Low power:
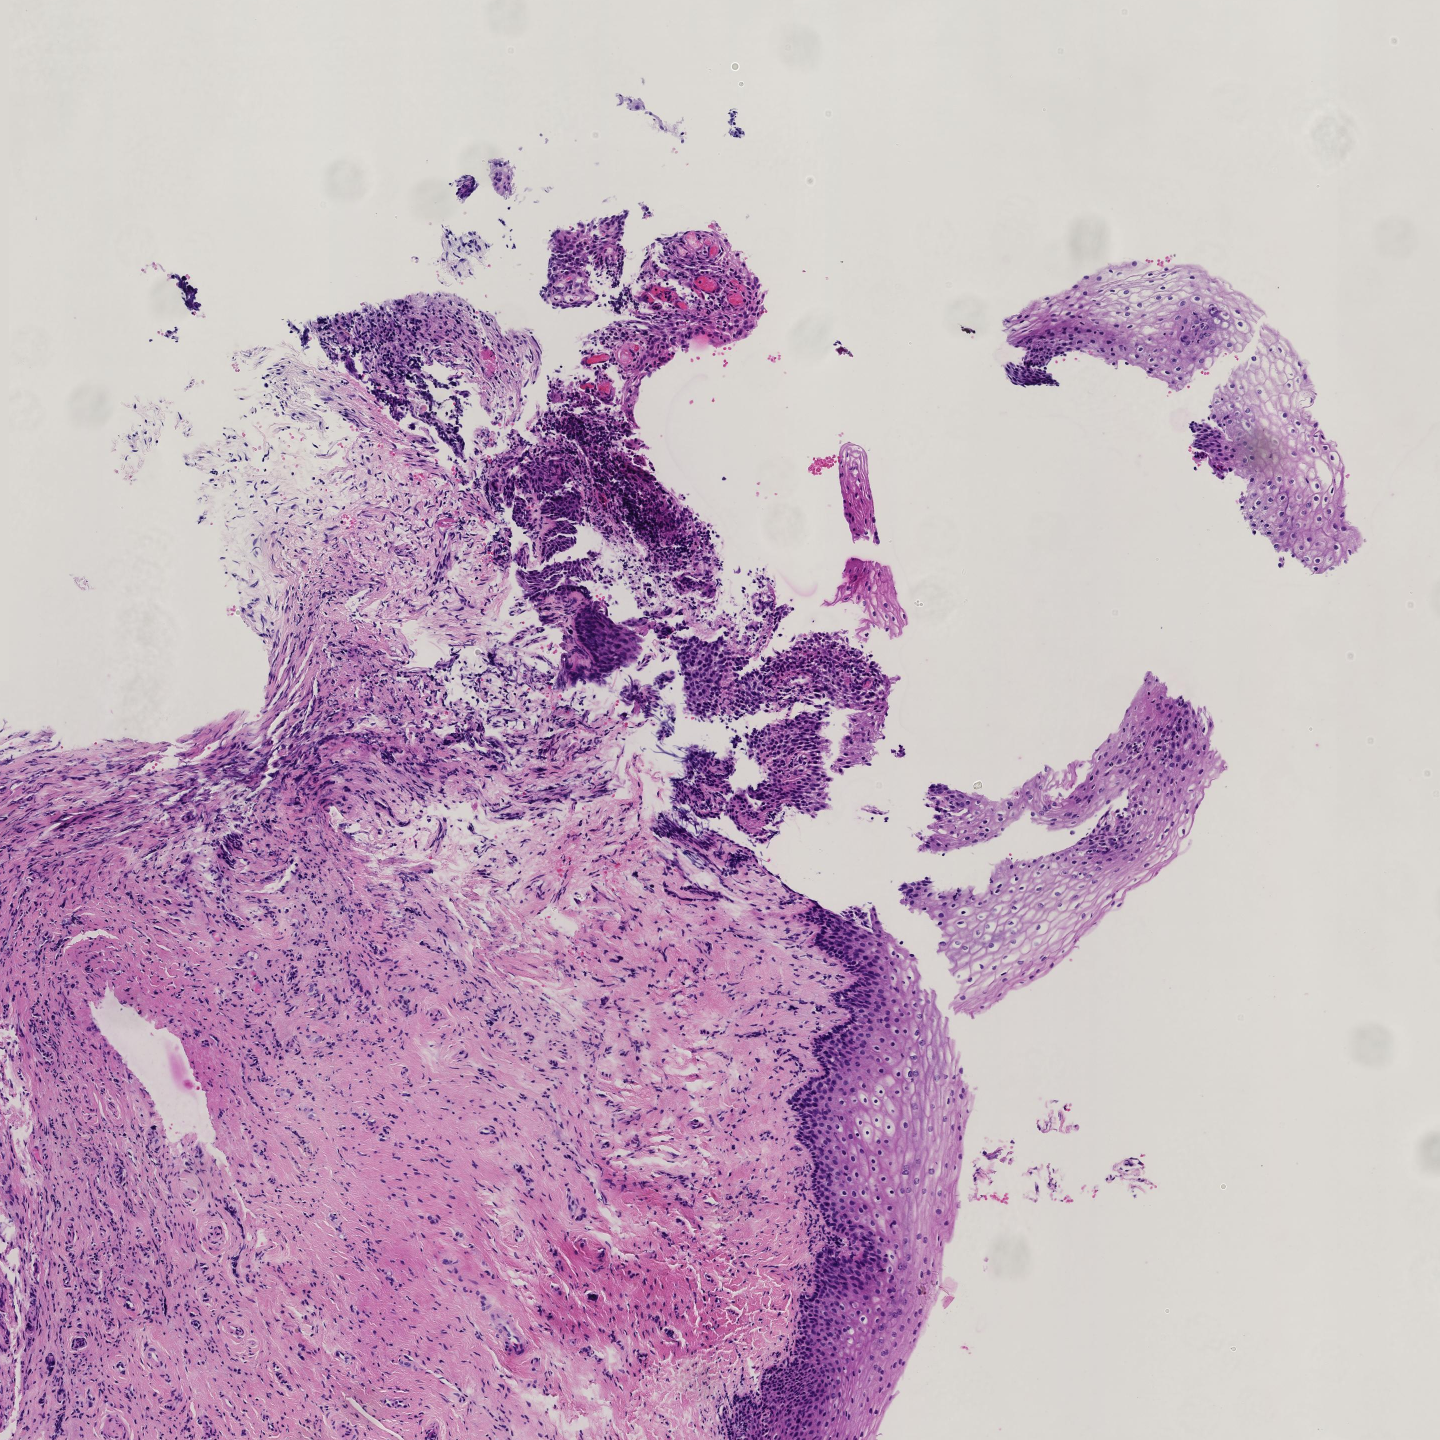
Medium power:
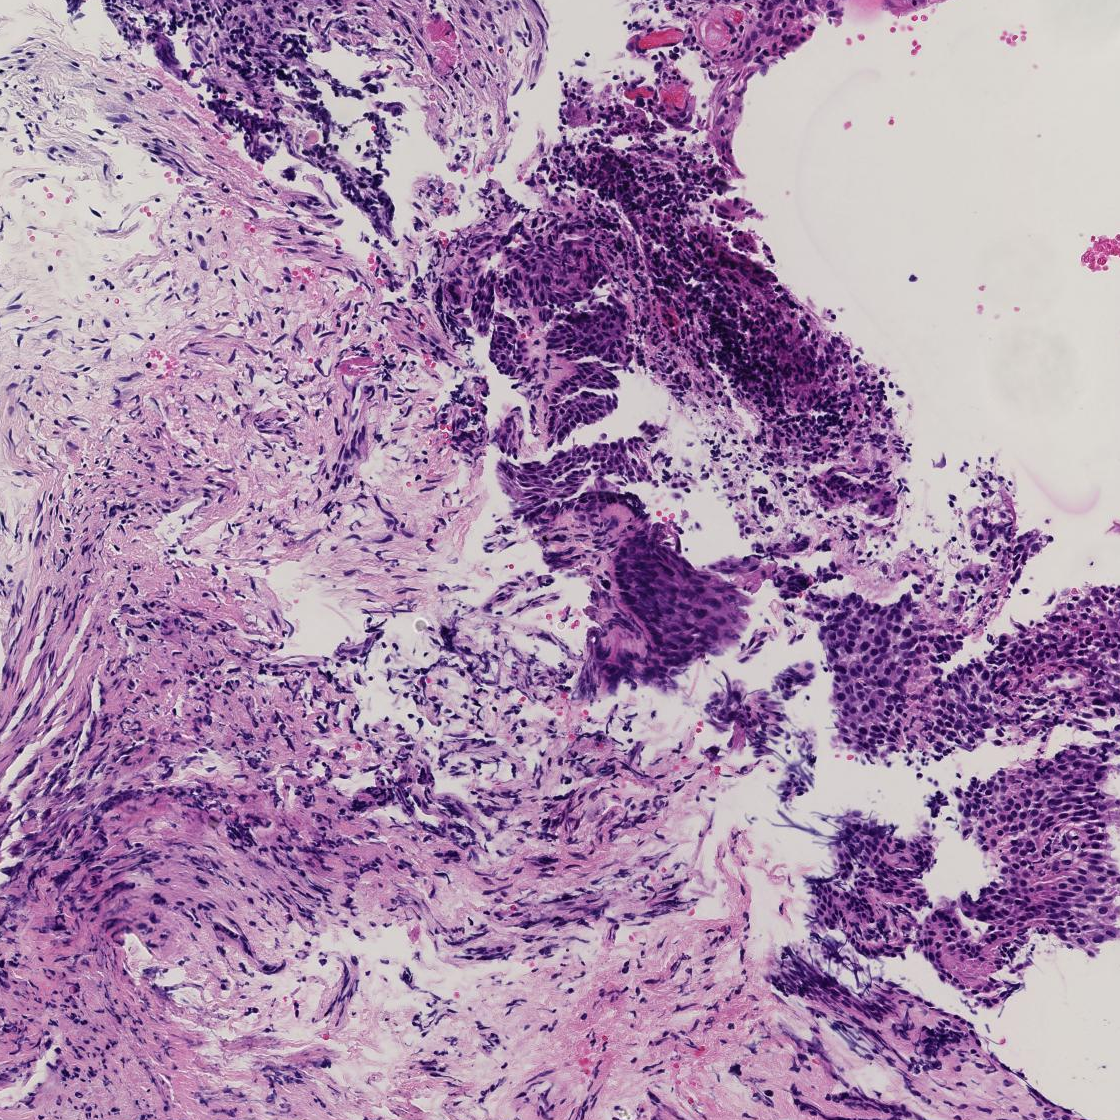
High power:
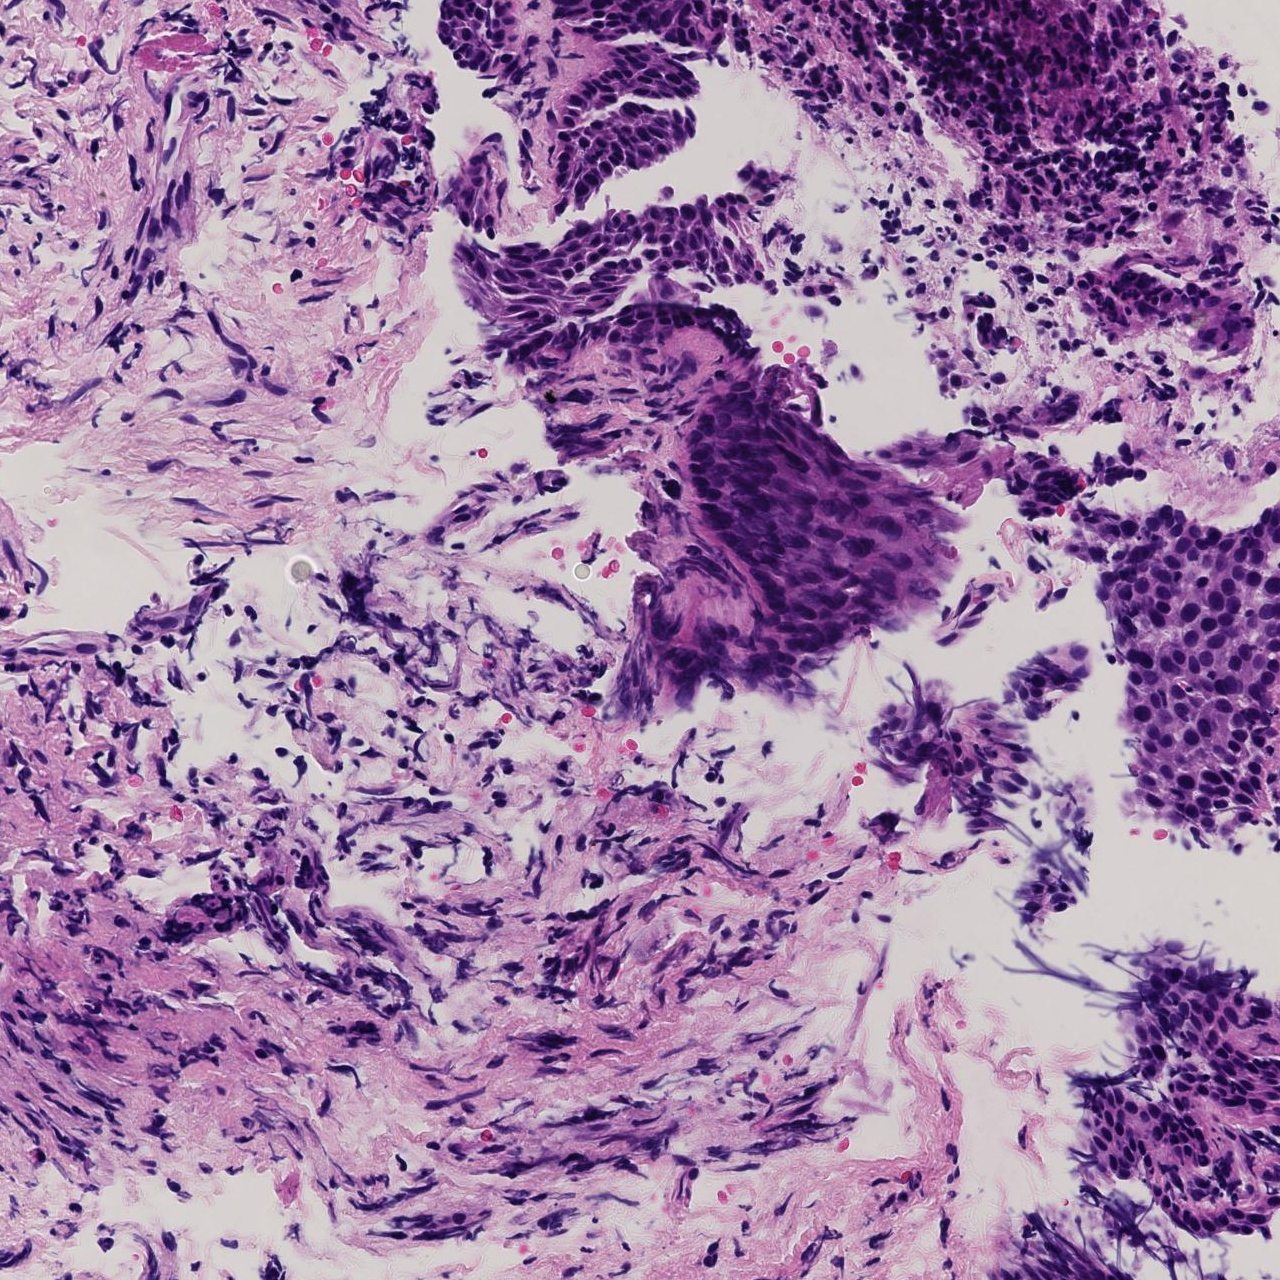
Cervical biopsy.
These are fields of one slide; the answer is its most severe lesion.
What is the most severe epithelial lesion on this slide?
Most severe finding on the slide: high-grade squamous intraepithelial lesion.